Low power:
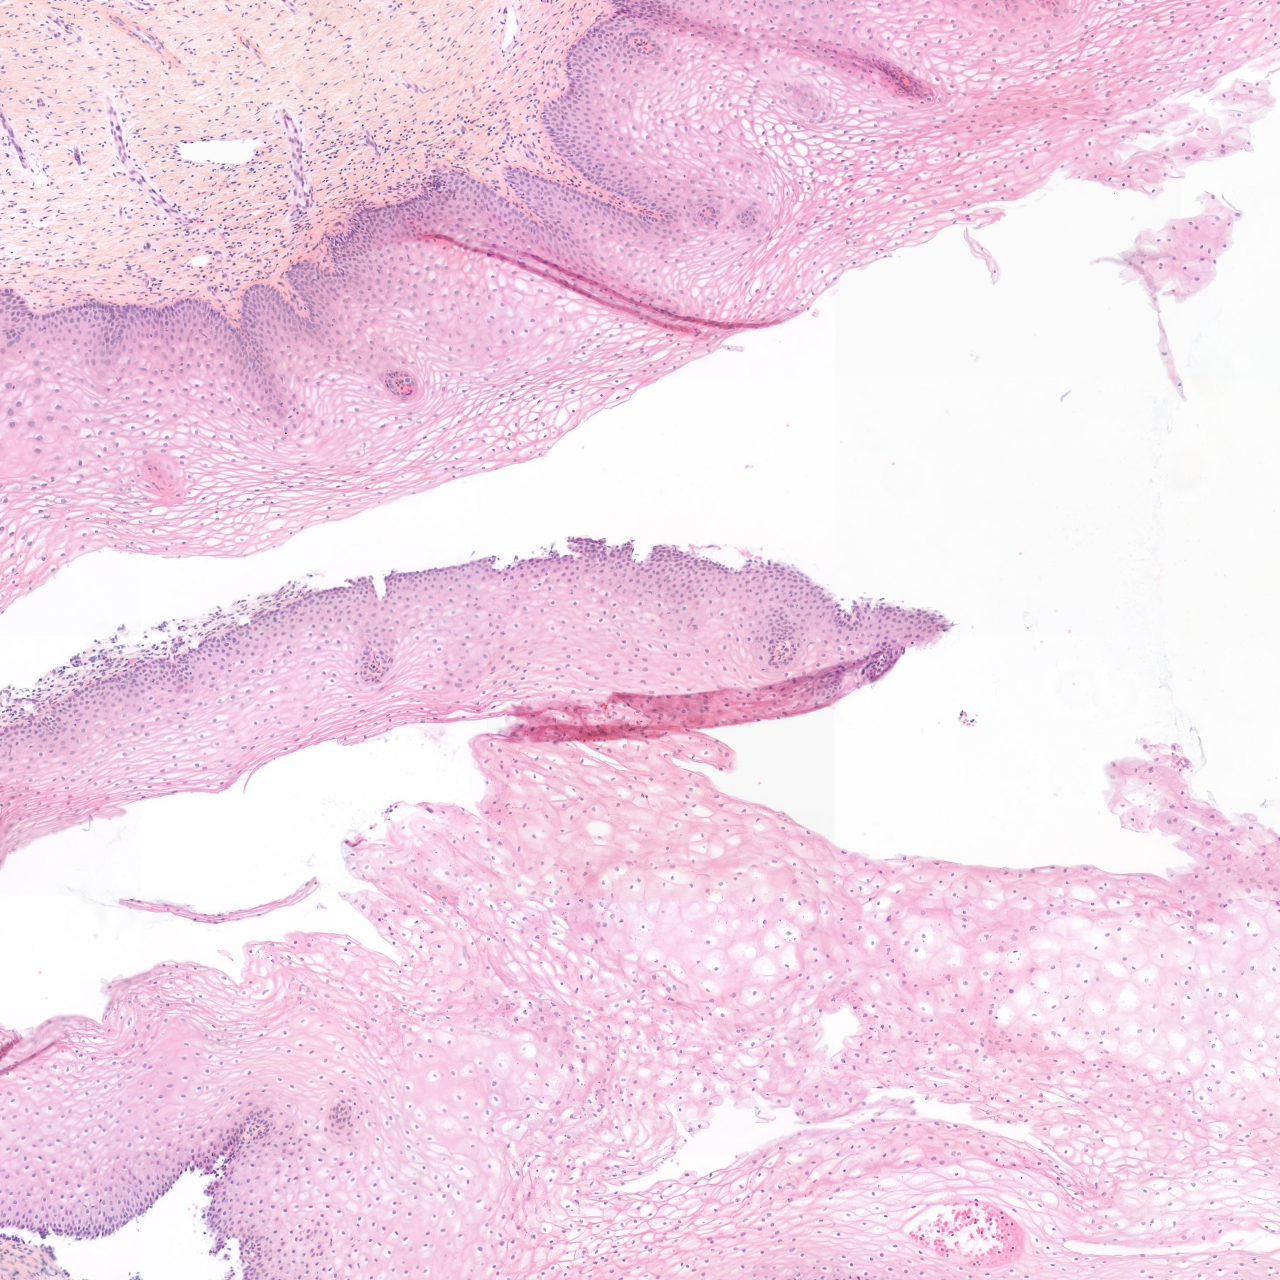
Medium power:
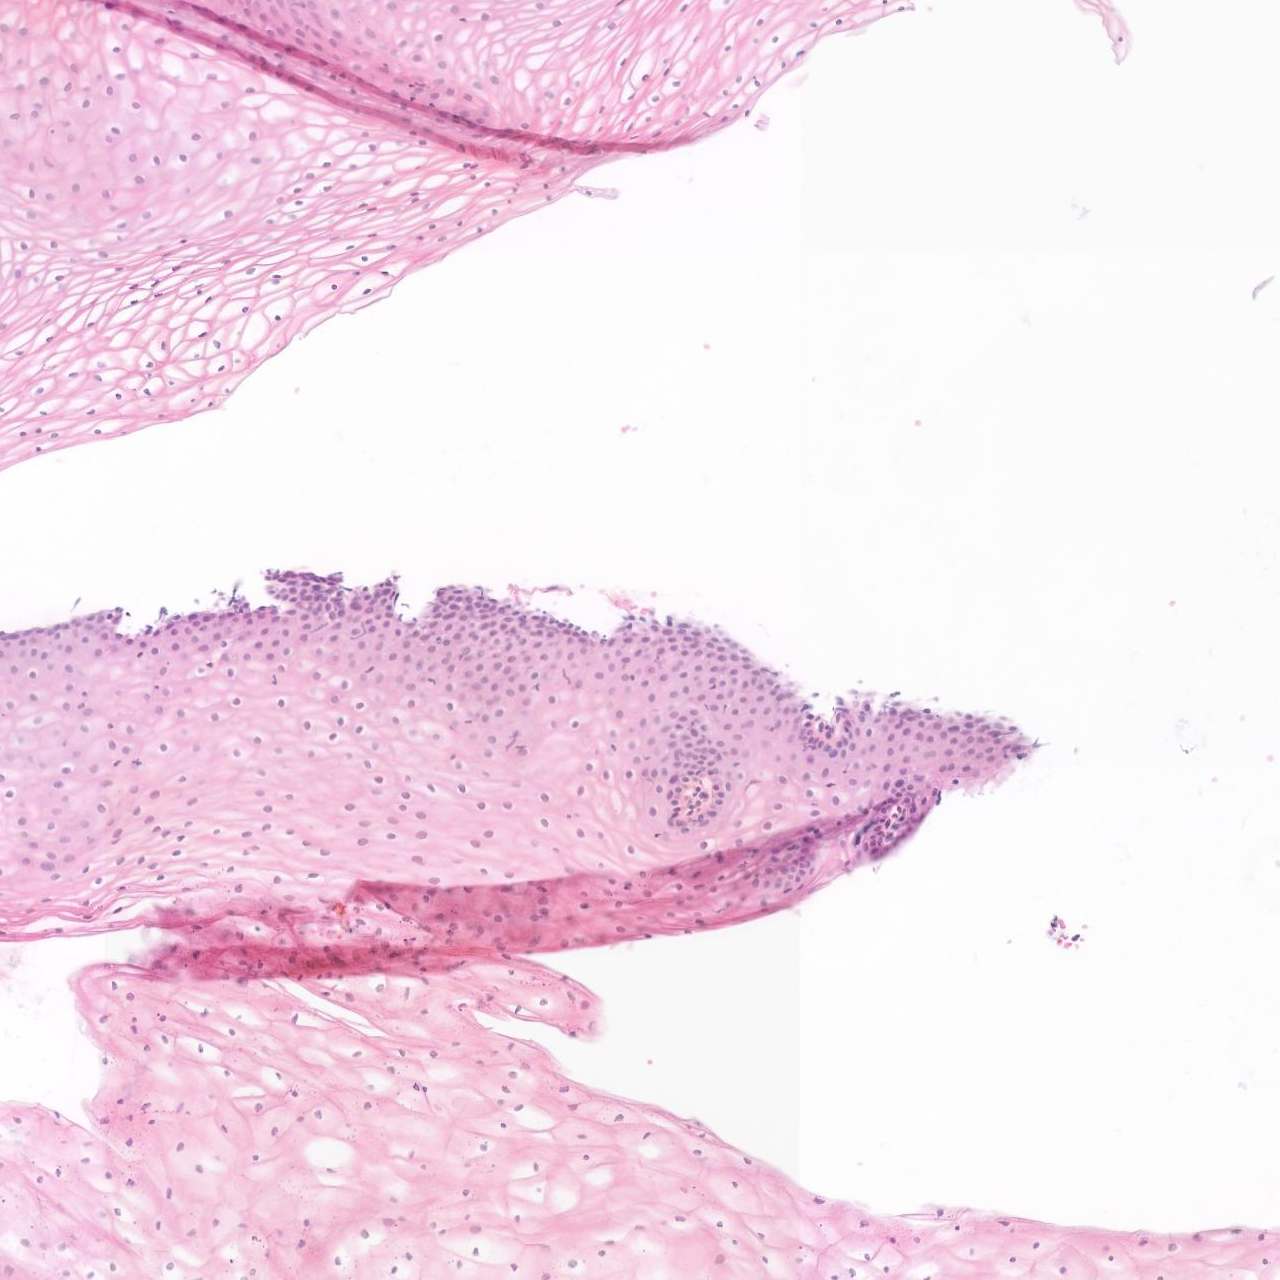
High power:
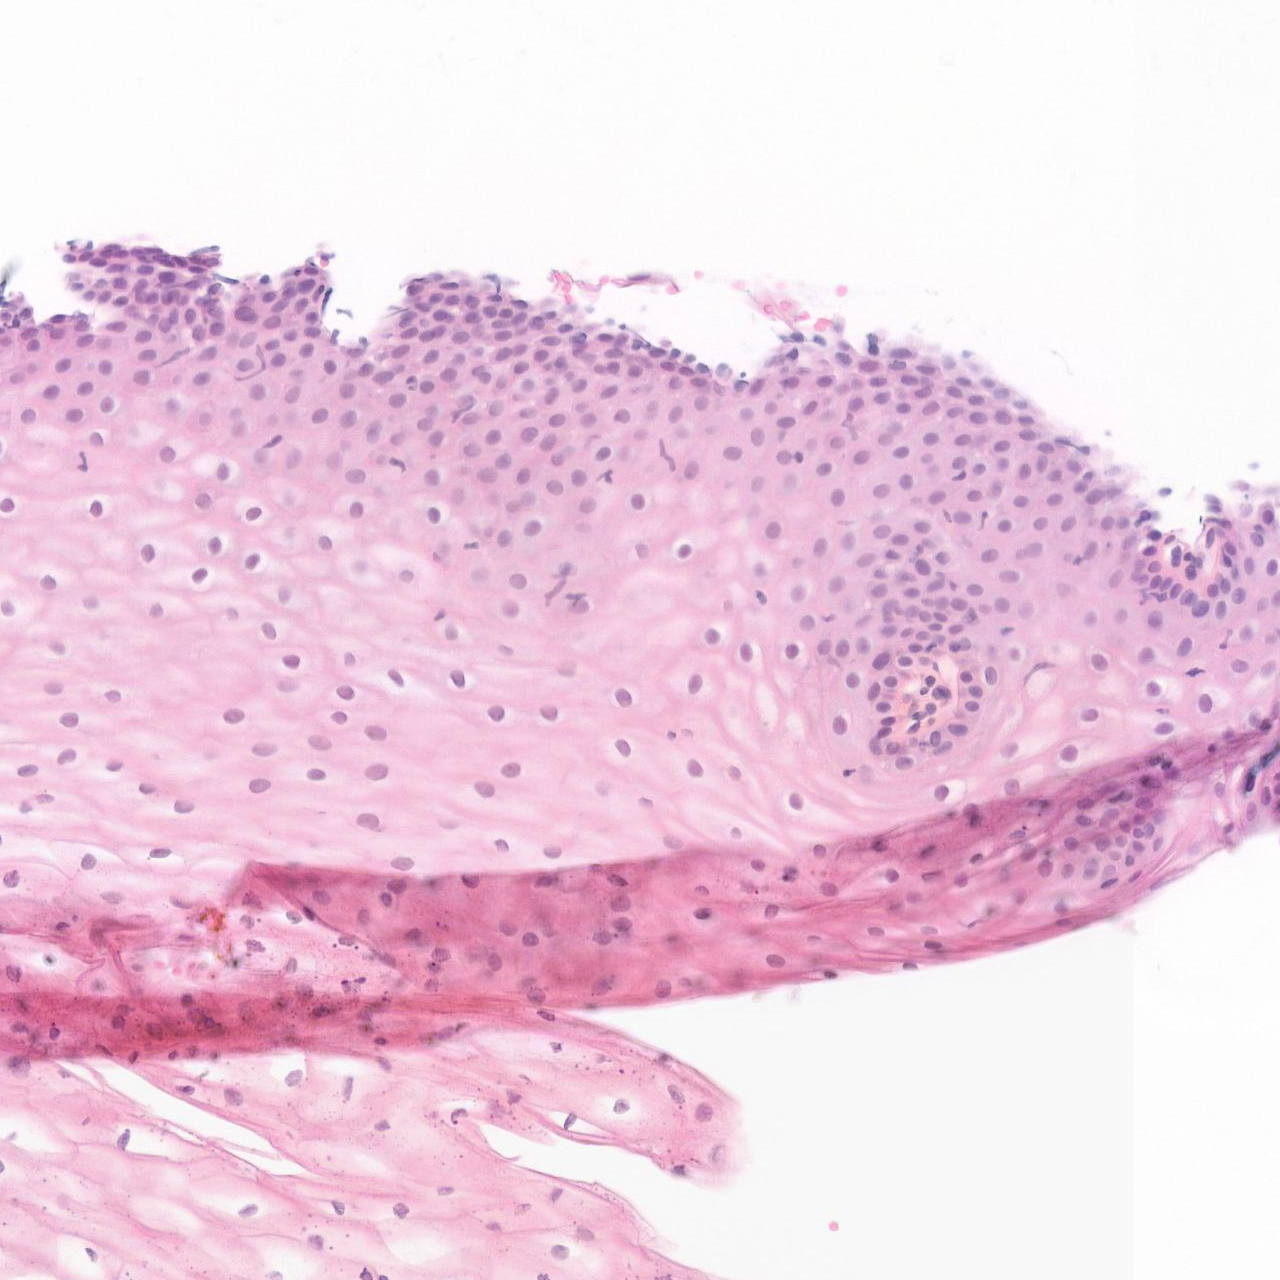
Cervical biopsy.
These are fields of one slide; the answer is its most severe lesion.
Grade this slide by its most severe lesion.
Most severe finding on the slide: benign.